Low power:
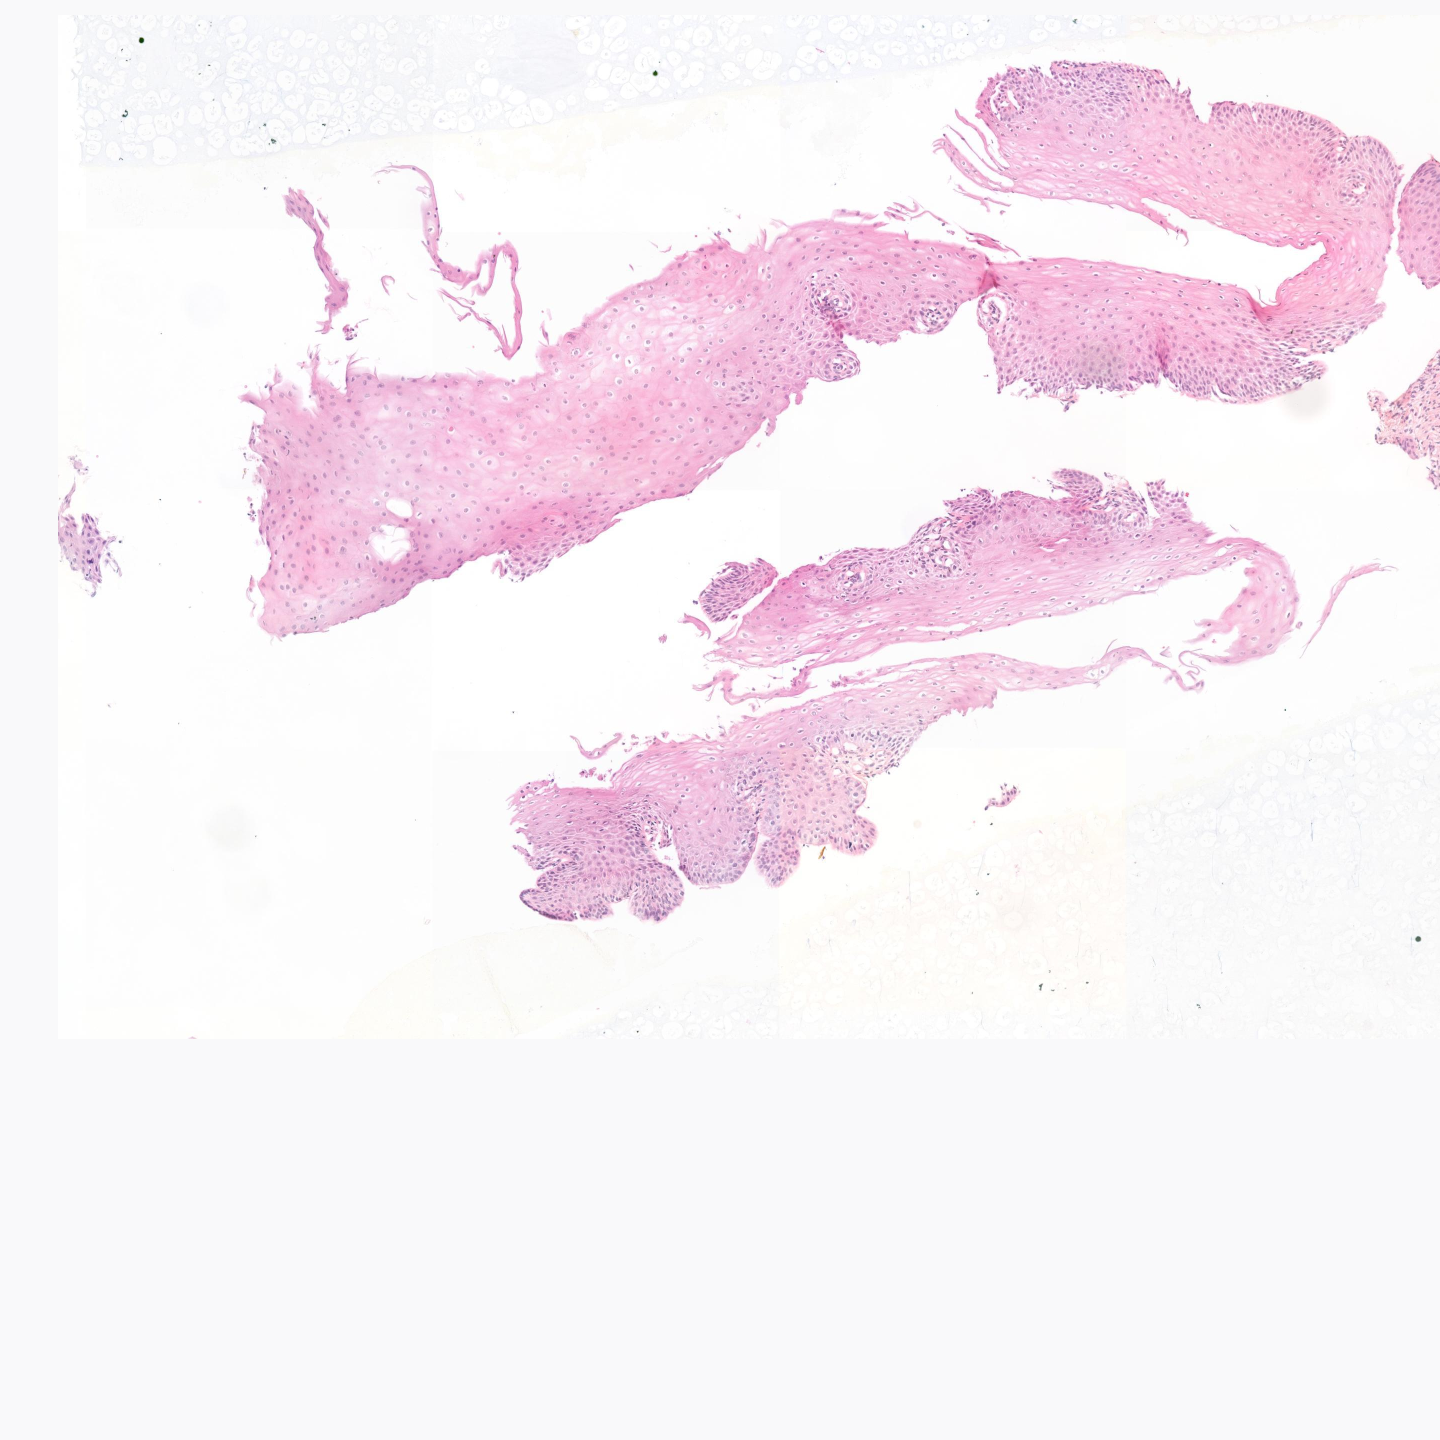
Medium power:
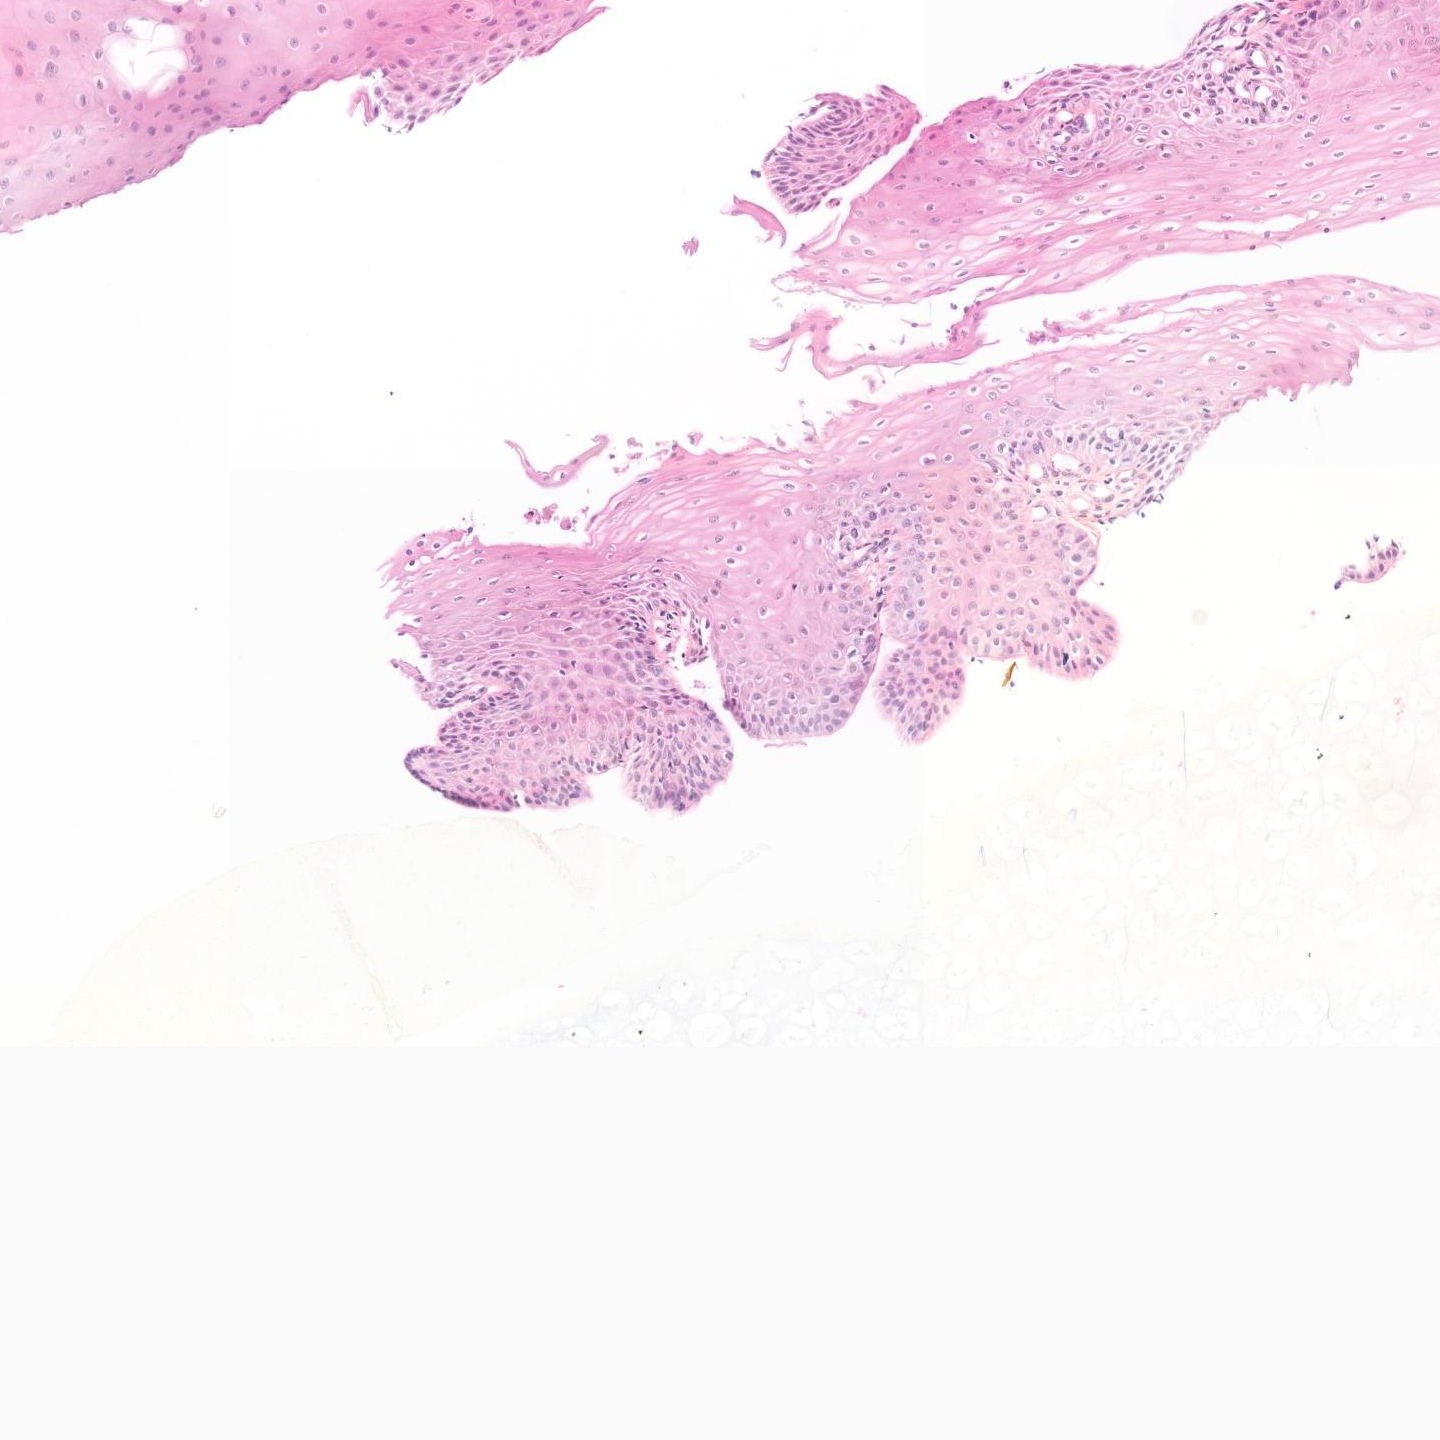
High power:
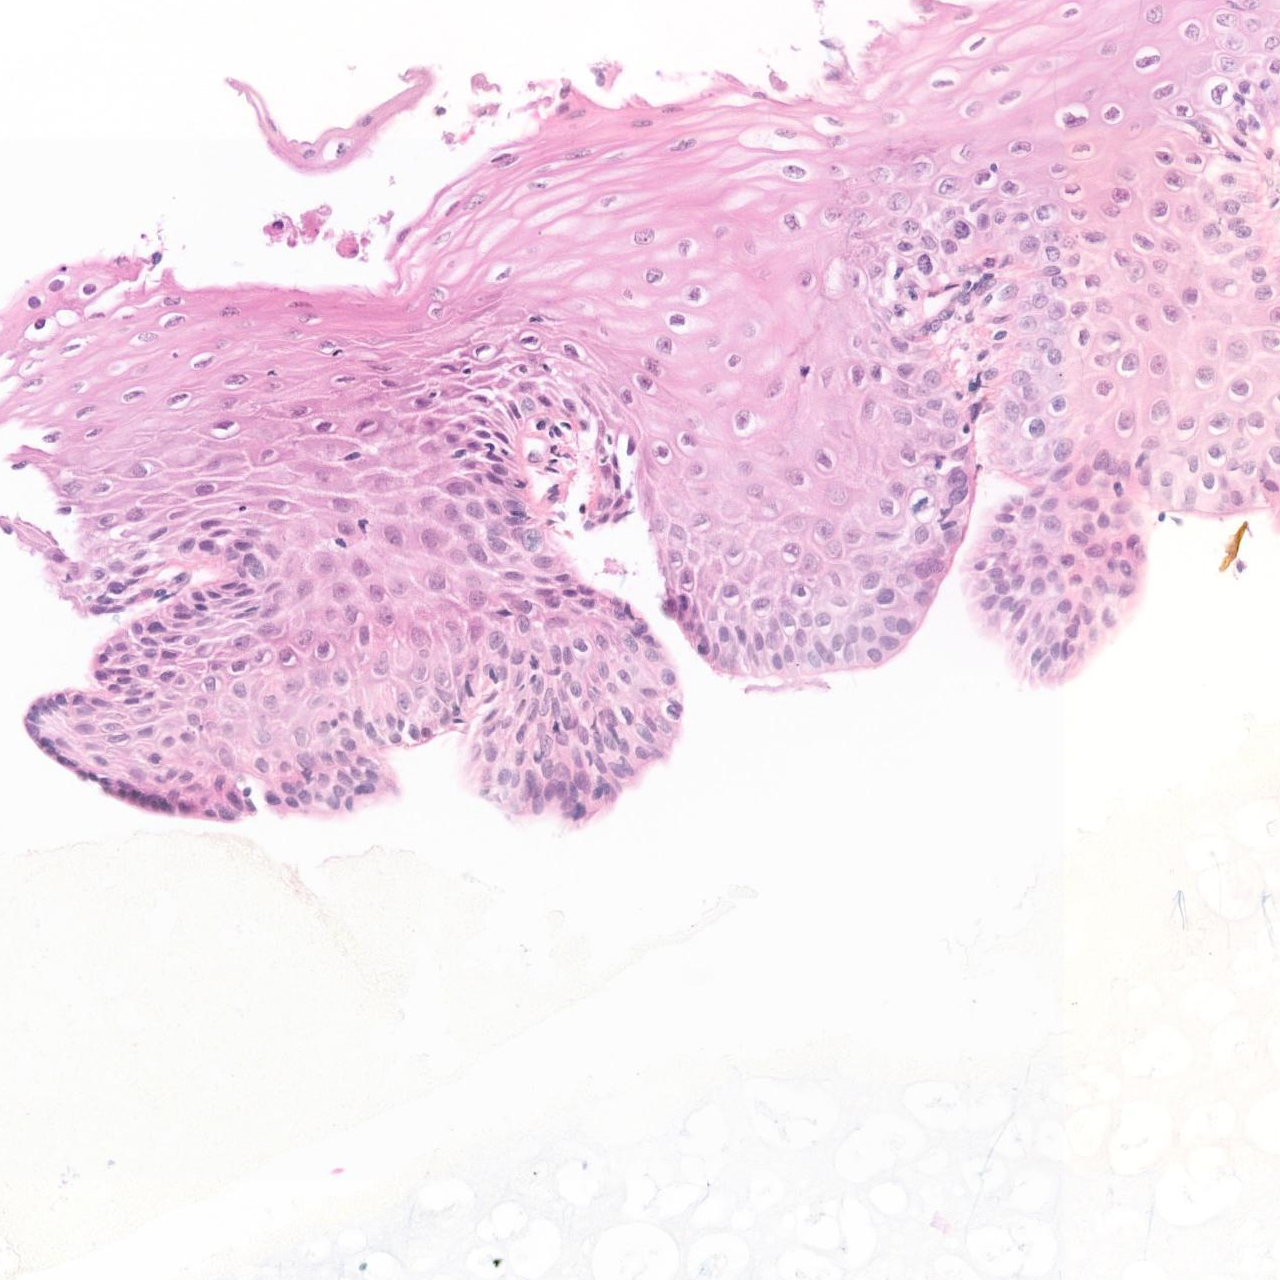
Cervical biopsy.
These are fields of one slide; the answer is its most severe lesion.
Most severe finding on the slide: benign (normal or subnormal).